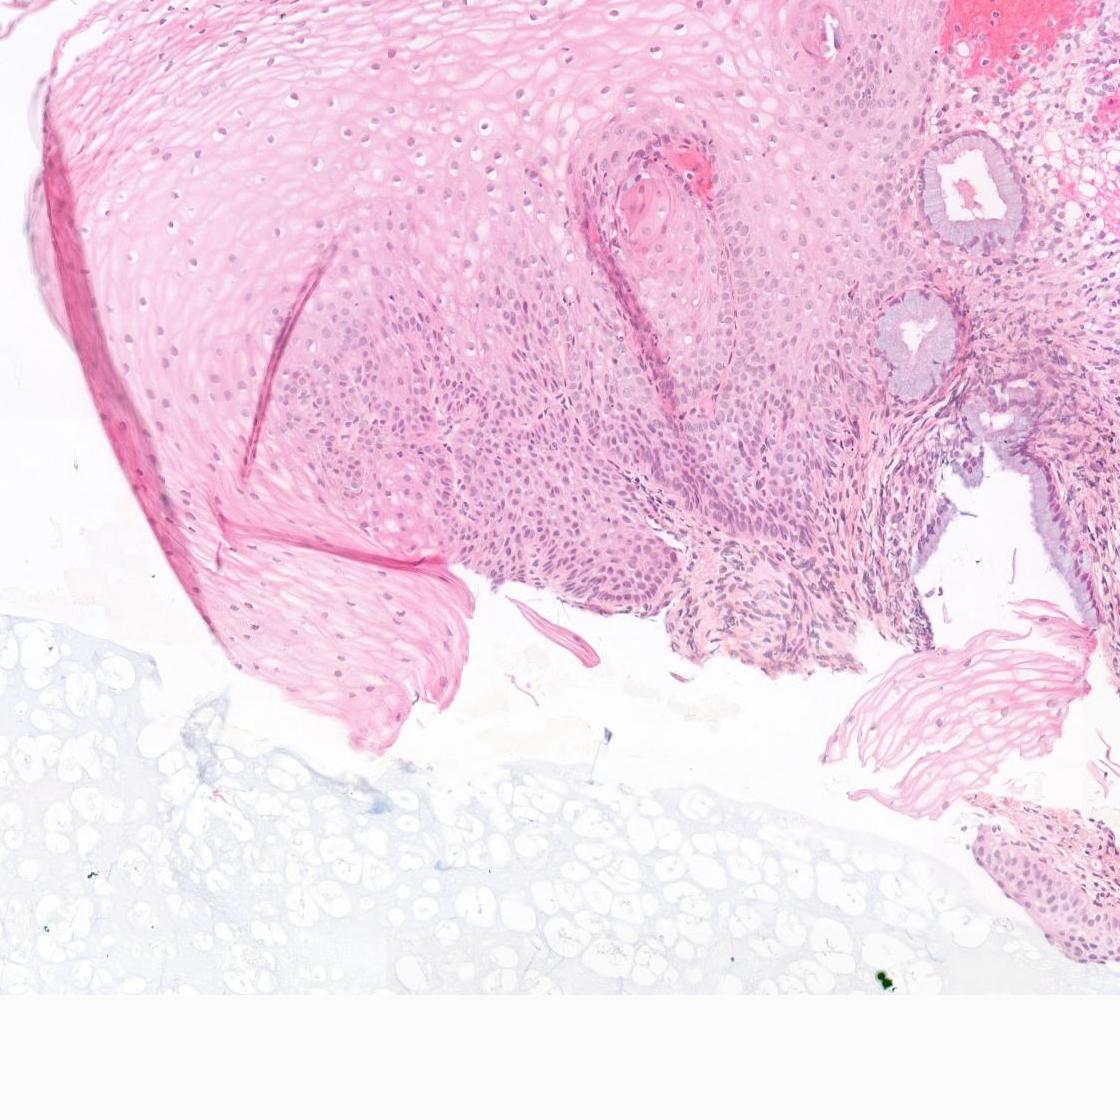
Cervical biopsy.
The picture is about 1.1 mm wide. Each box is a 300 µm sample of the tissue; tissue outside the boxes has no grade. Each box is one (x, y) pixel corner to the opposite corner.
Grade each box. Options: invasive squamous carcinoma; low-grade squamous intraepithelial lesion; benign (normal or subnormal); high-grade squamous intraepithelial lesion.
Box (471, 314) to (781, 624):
Benign (normal or subnormal).
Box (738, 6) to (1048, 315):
Benign (normal or subnormal).
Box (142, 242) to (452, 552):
Benign (normal or subnormal).